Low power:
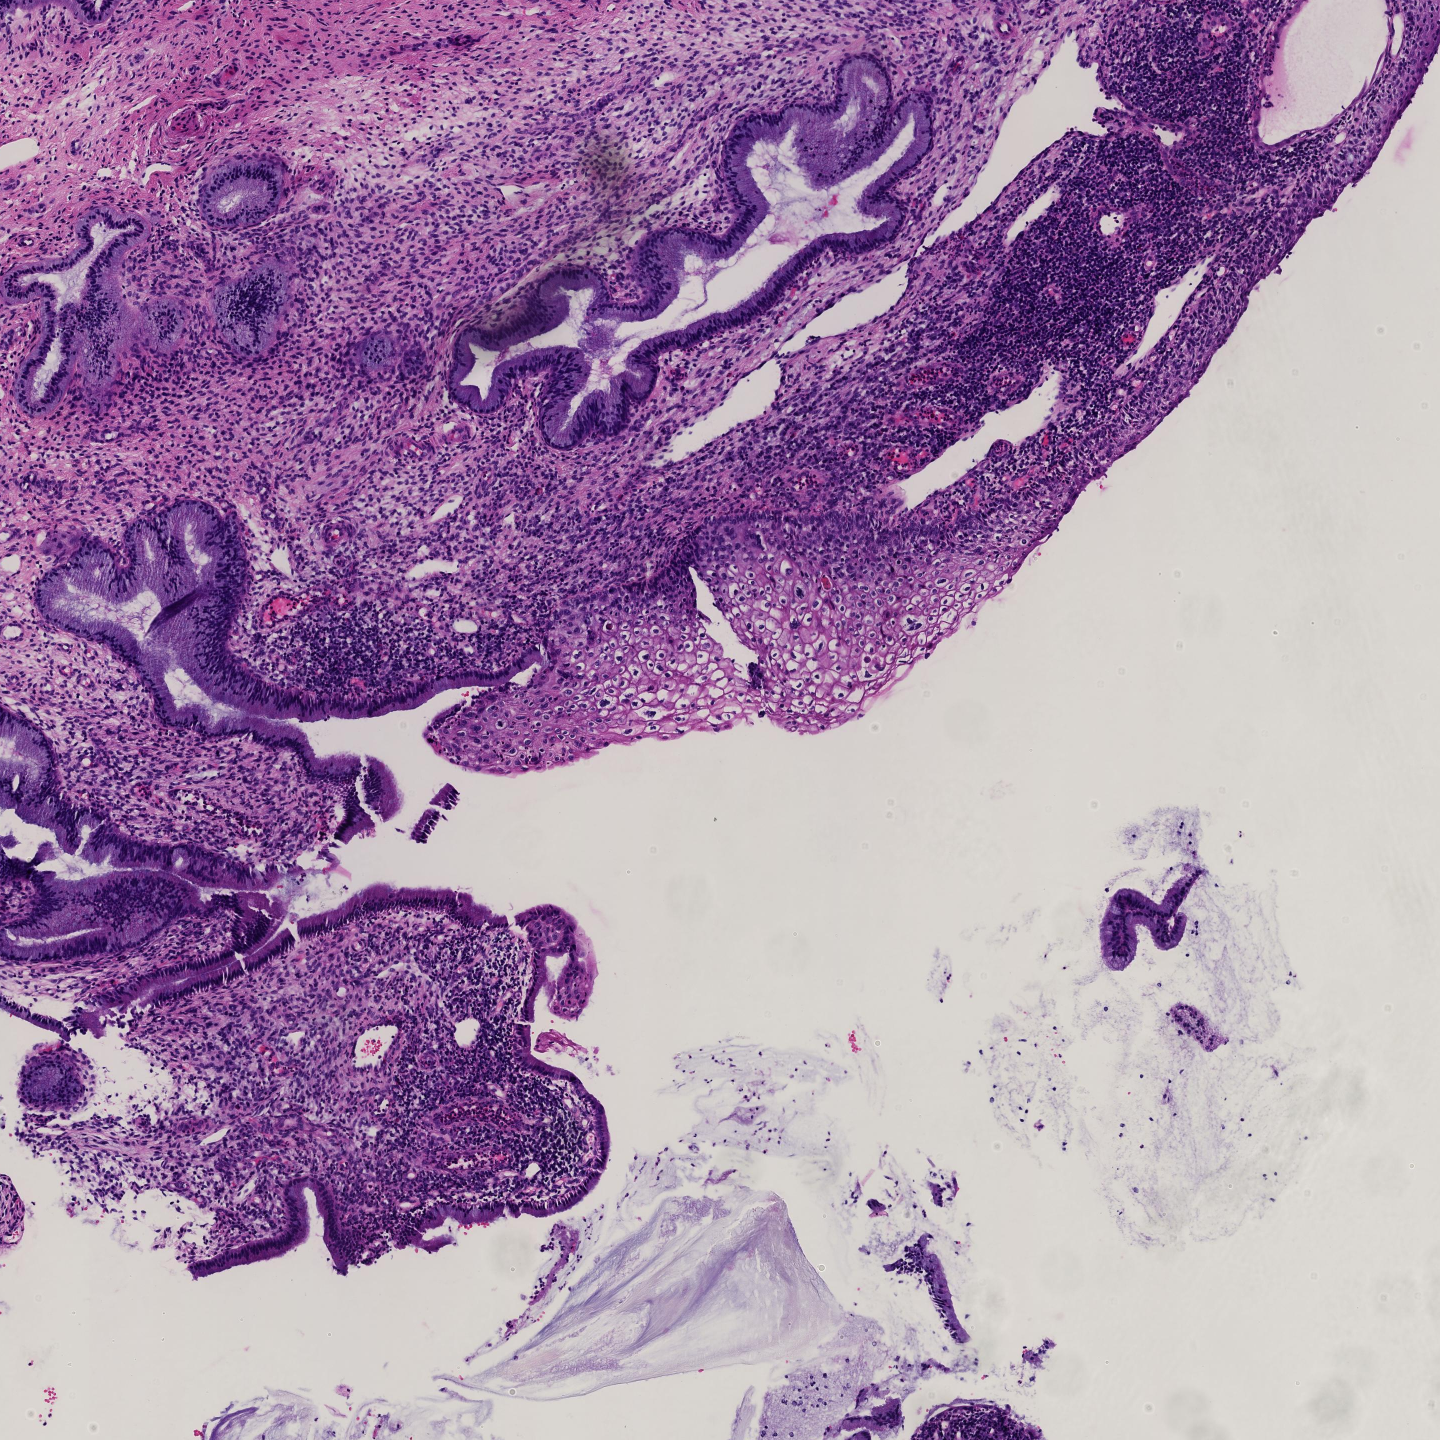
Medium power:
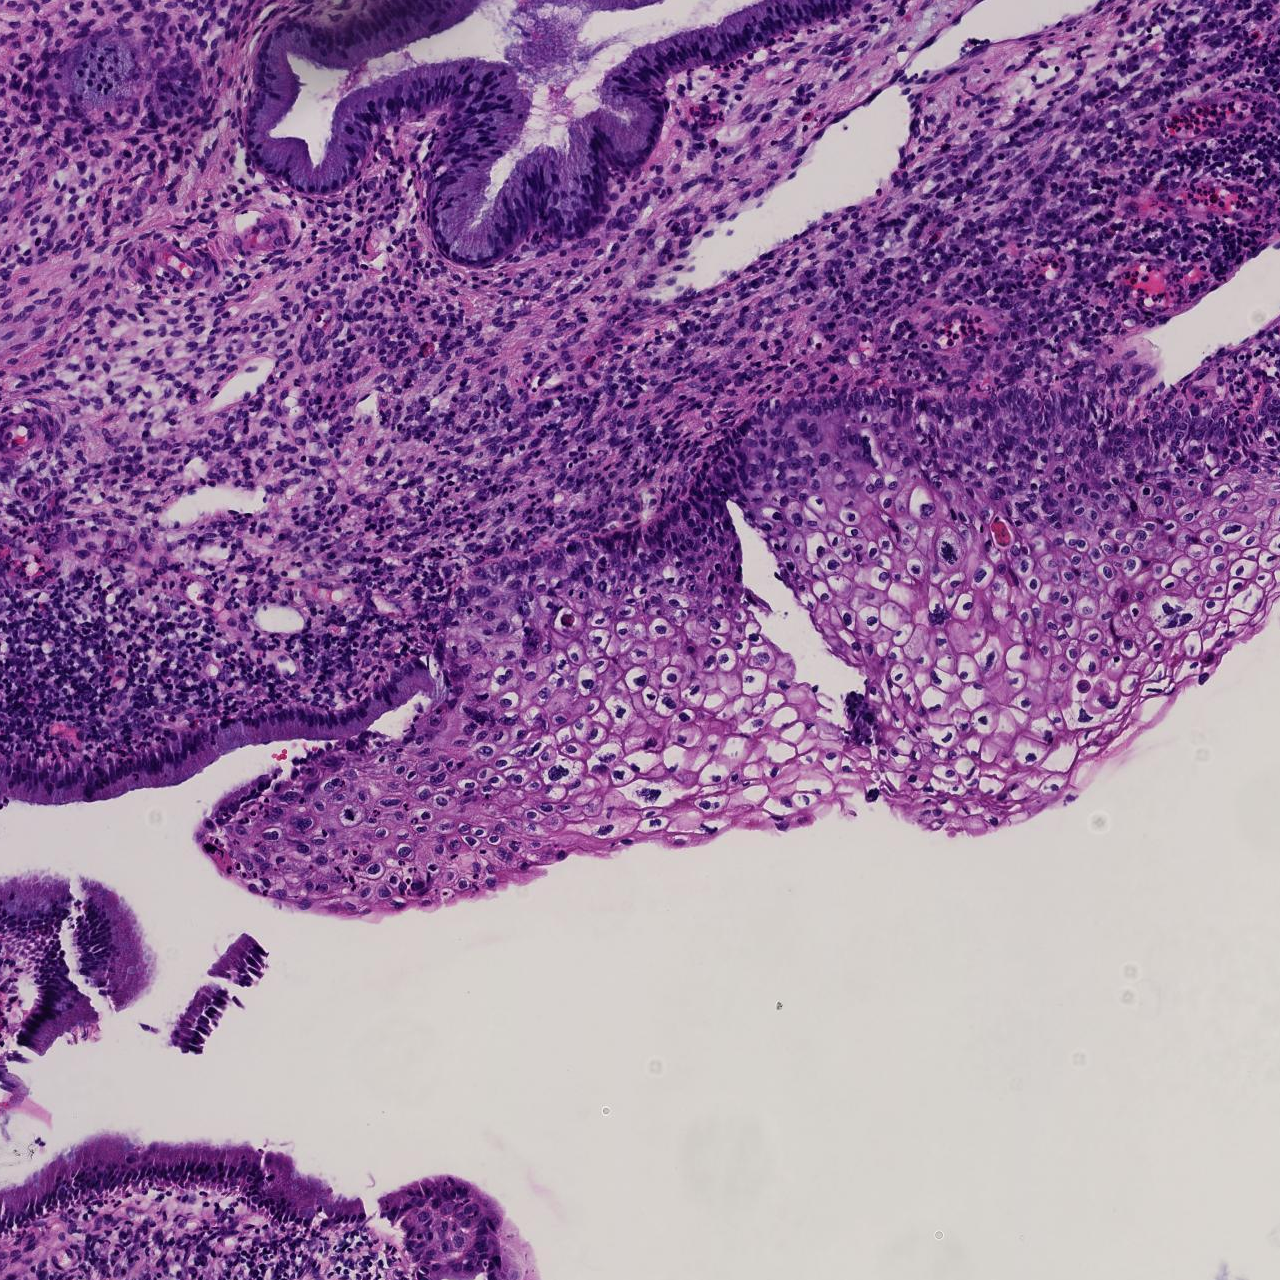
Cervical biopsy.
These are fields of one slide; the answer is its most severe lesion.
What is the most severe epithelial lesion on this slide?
LSIL (low-grade squamous intraepithelial lesion).